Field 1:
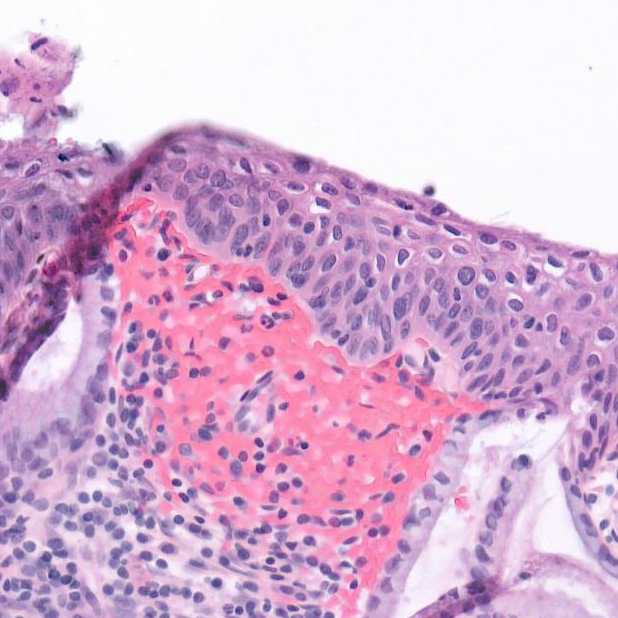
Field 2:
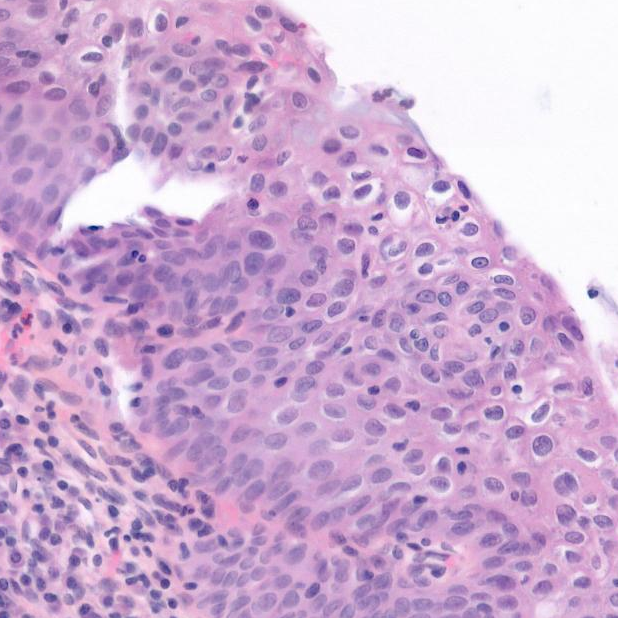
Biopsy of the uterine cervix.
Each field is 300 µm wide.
Field 1: LSIL (low-grade squamous intraepithelial lesion).
Field 2: LSIL (low-grade squamous intraepithelial lesion).